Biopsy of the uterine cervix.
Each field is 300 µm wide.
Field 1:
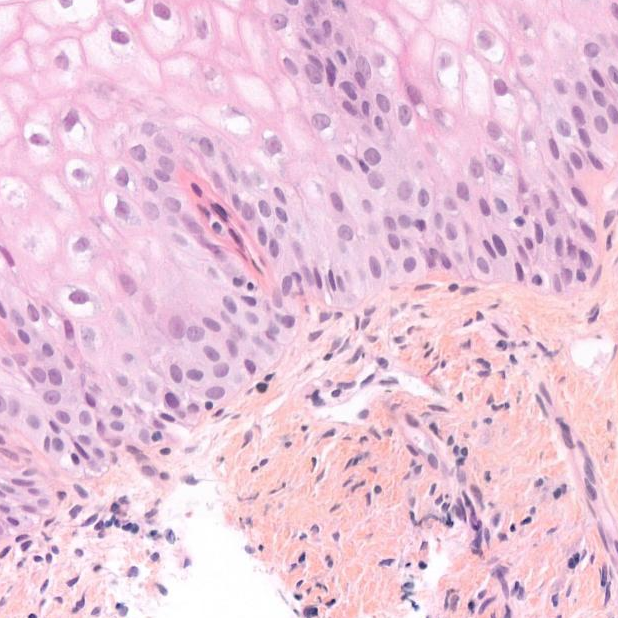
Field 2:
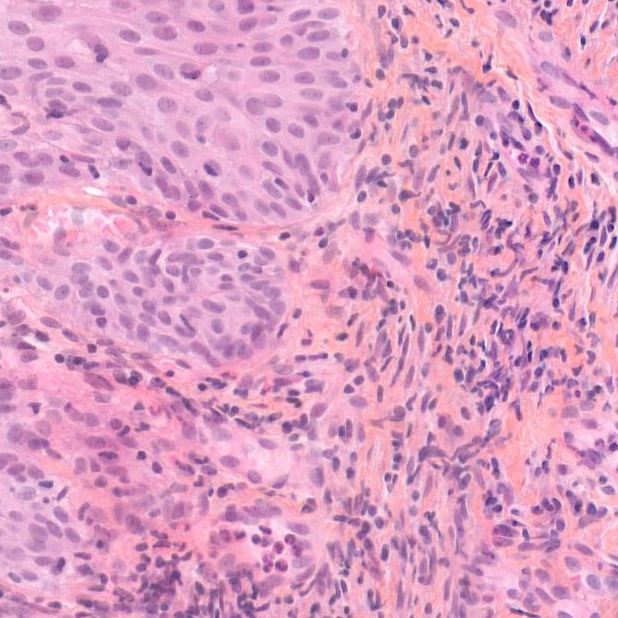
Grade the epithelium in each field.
Field 1: benign (normal or subnormal).
Field 2: benign (normal or subnormal).